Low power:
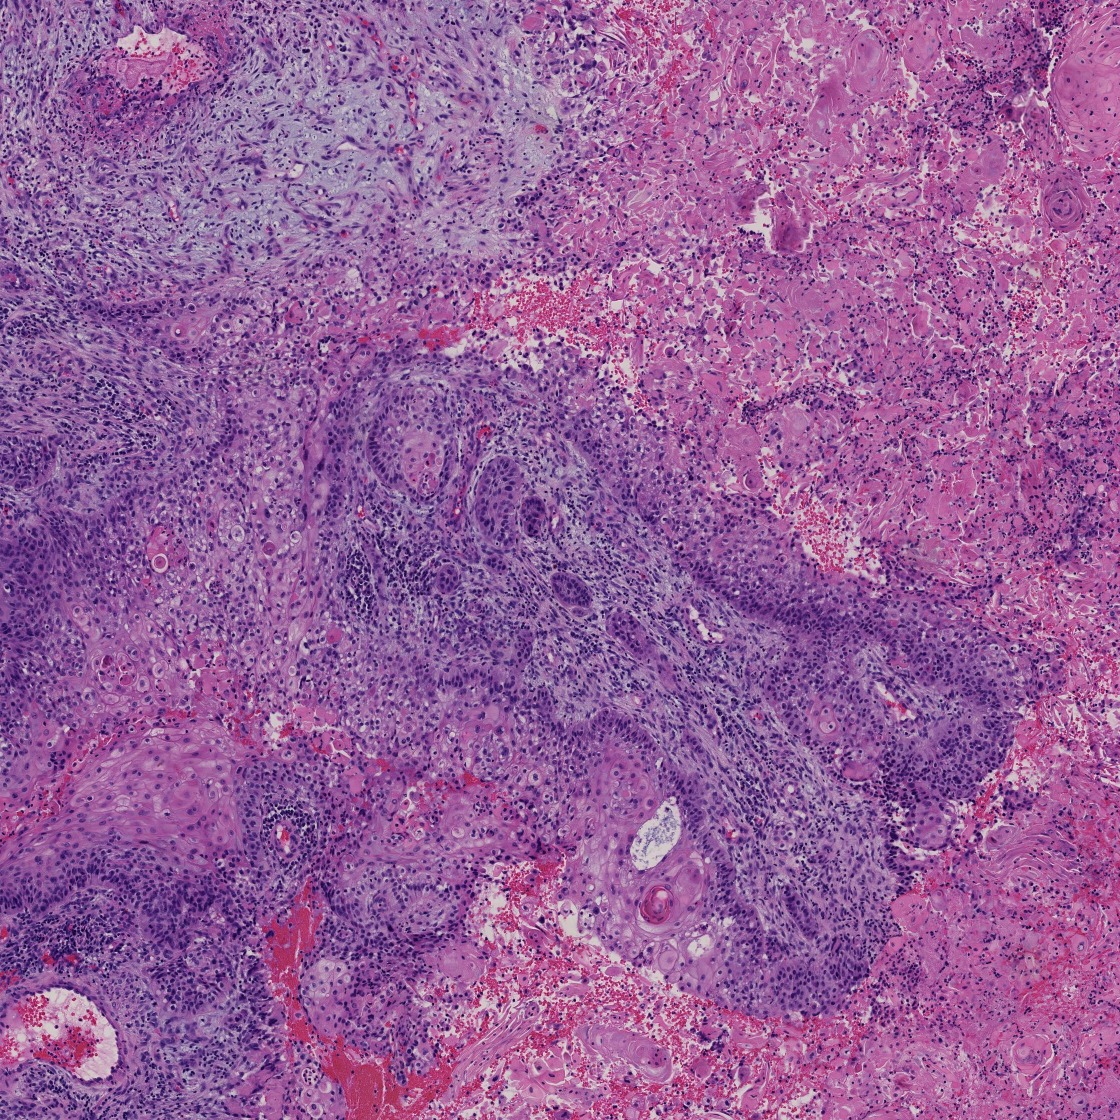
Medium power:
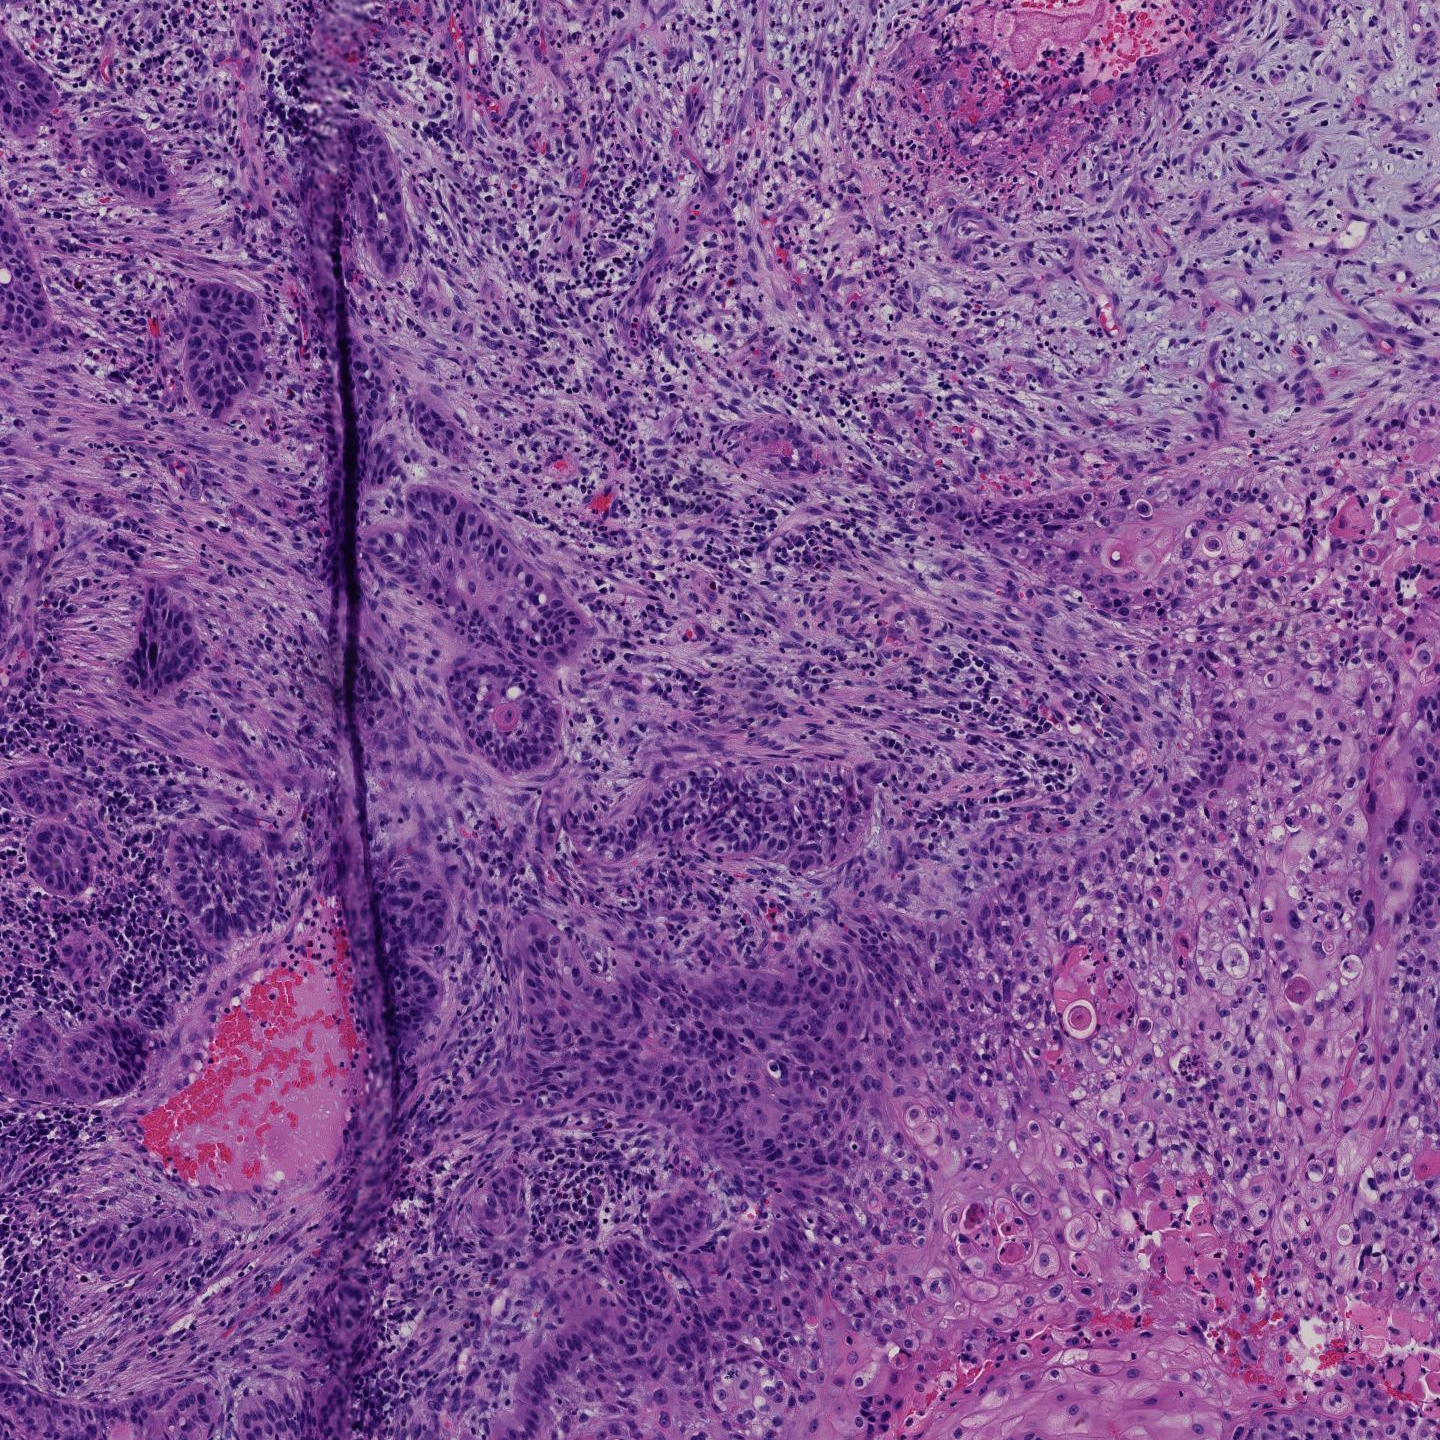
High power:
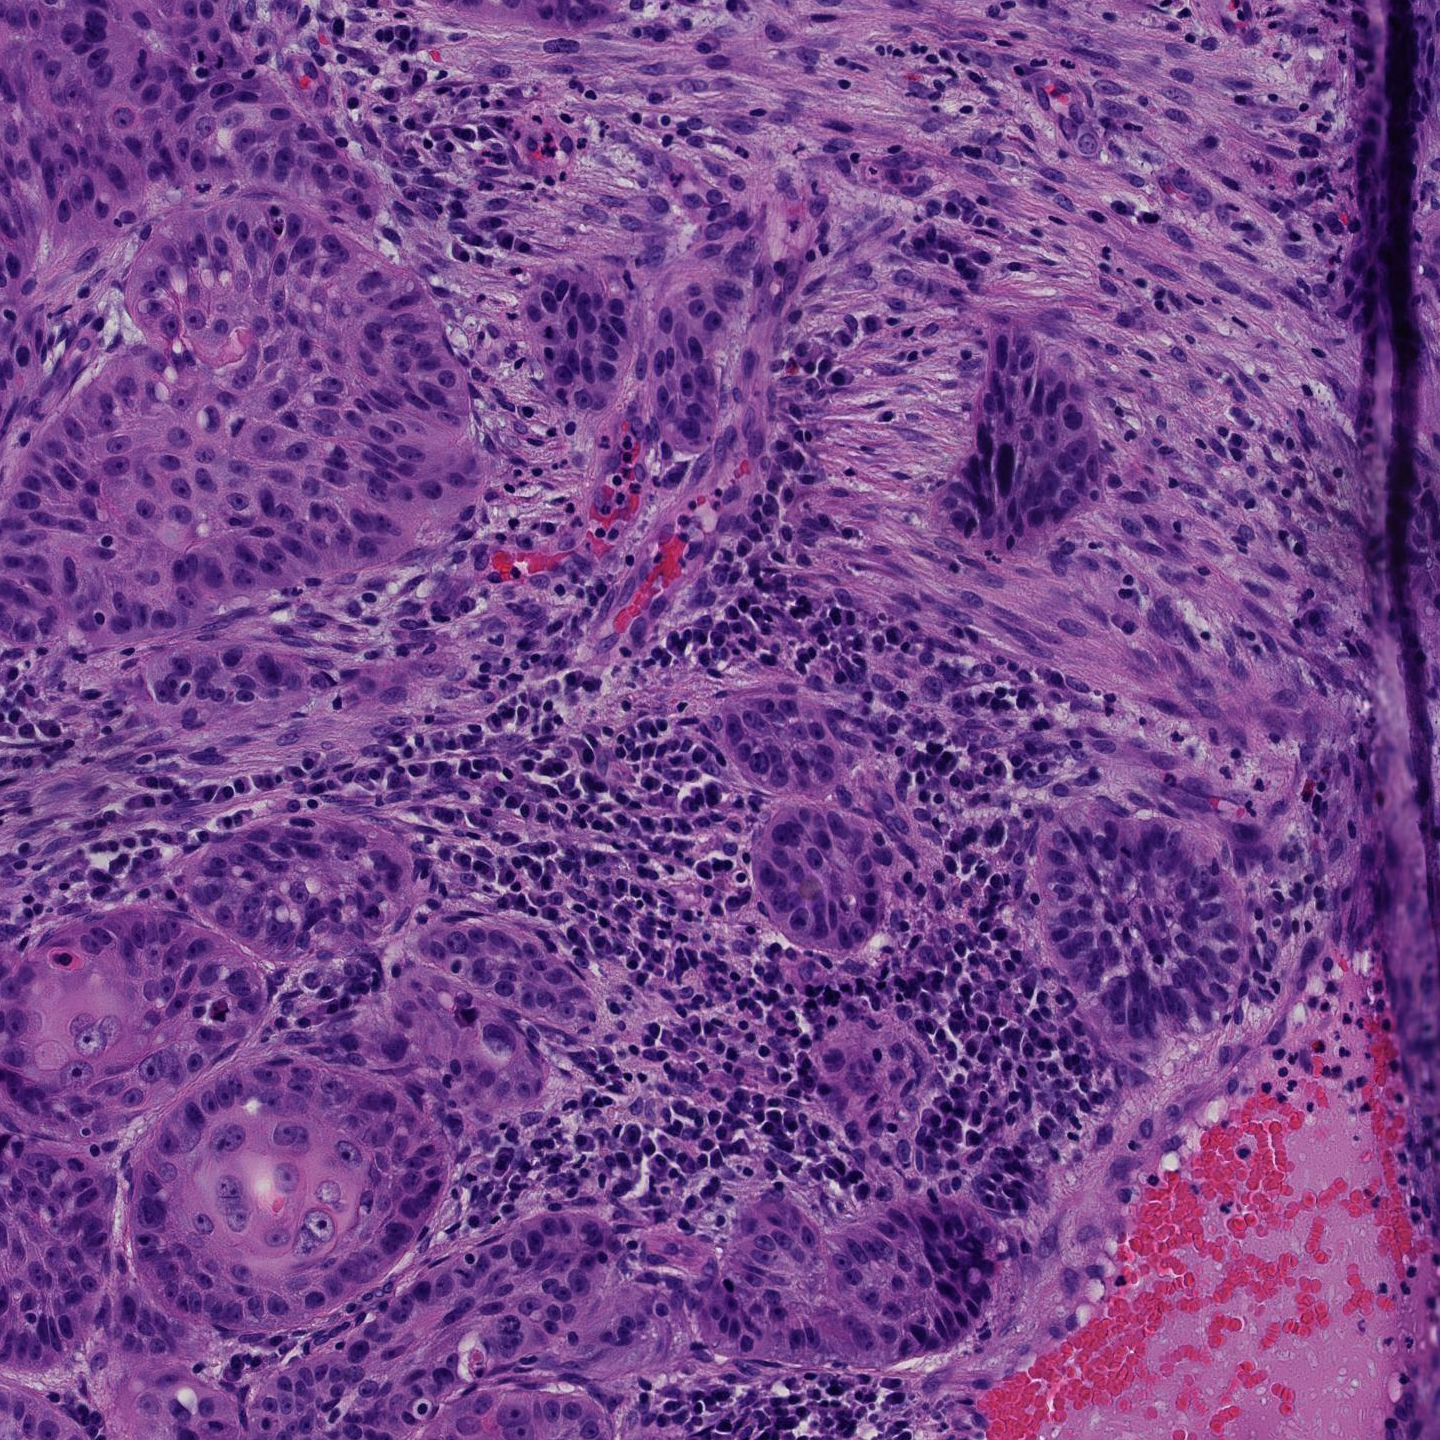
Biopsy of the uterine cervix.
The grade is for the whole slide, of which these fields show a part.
Invasive cancer (squamous carcinoma).